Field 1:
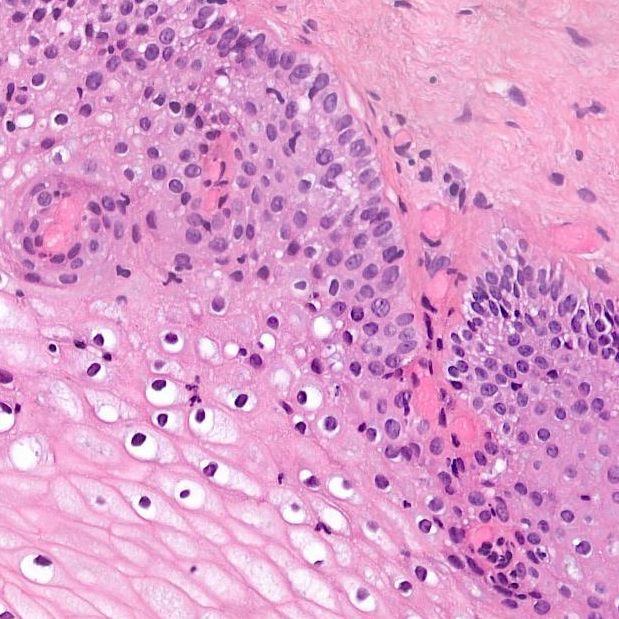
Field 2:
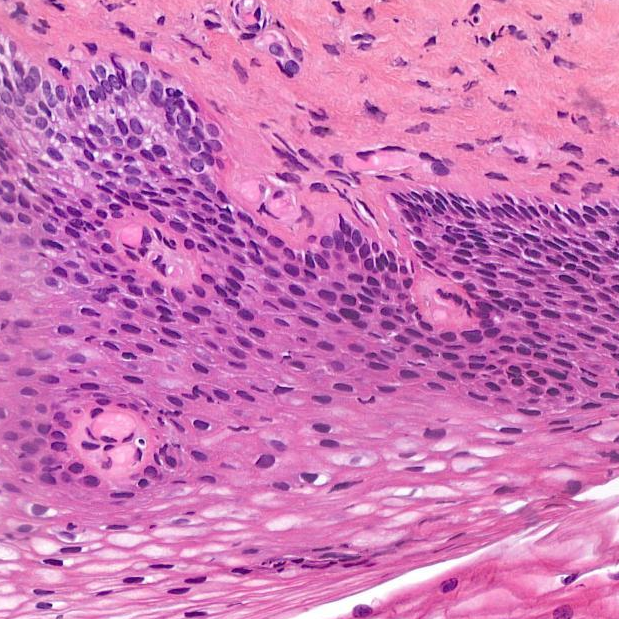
Cervical biopsy.
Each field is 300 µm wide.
Field 1: benign (normal or subnormal).
Field 2: benign (normal or subnormal).